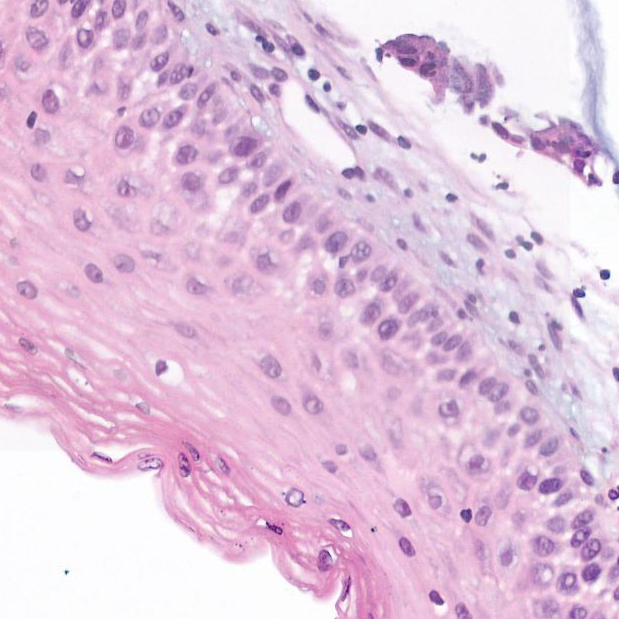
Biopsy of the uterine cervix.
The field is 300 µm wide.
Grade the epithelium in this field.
Benign.